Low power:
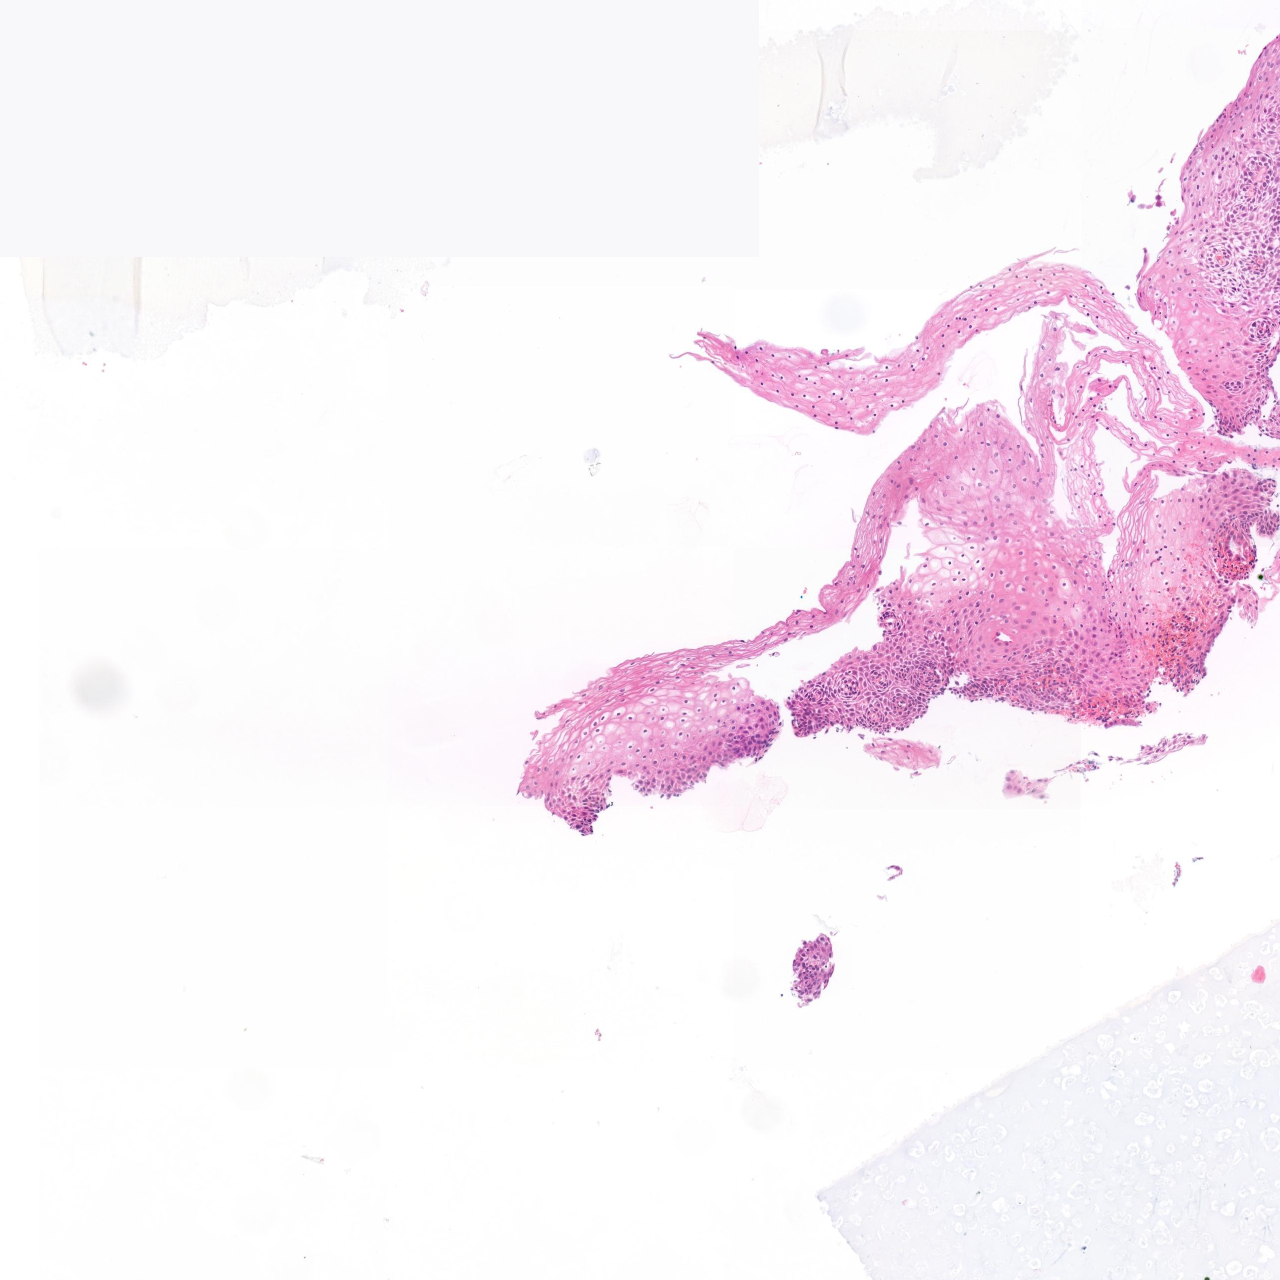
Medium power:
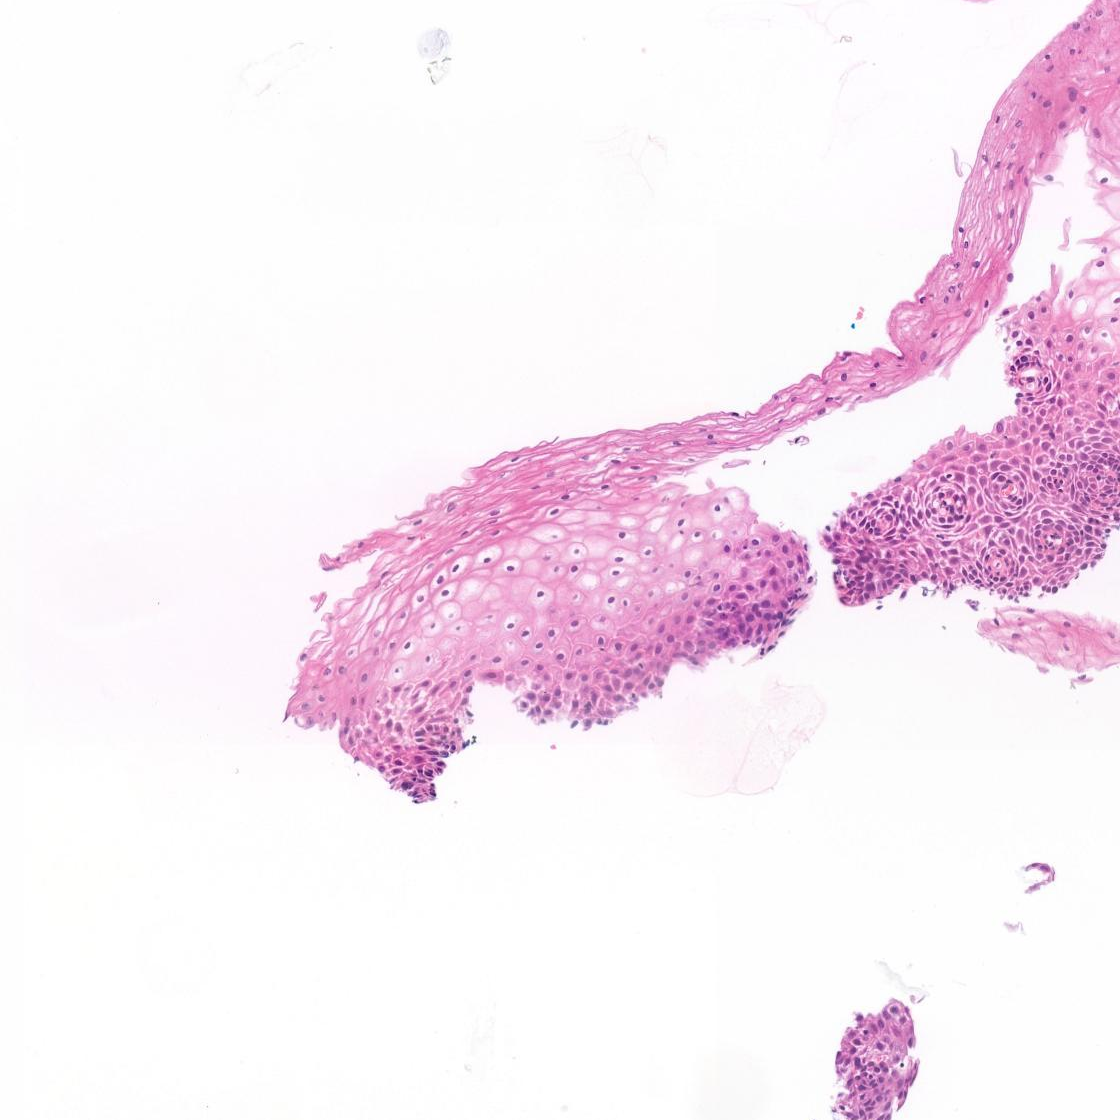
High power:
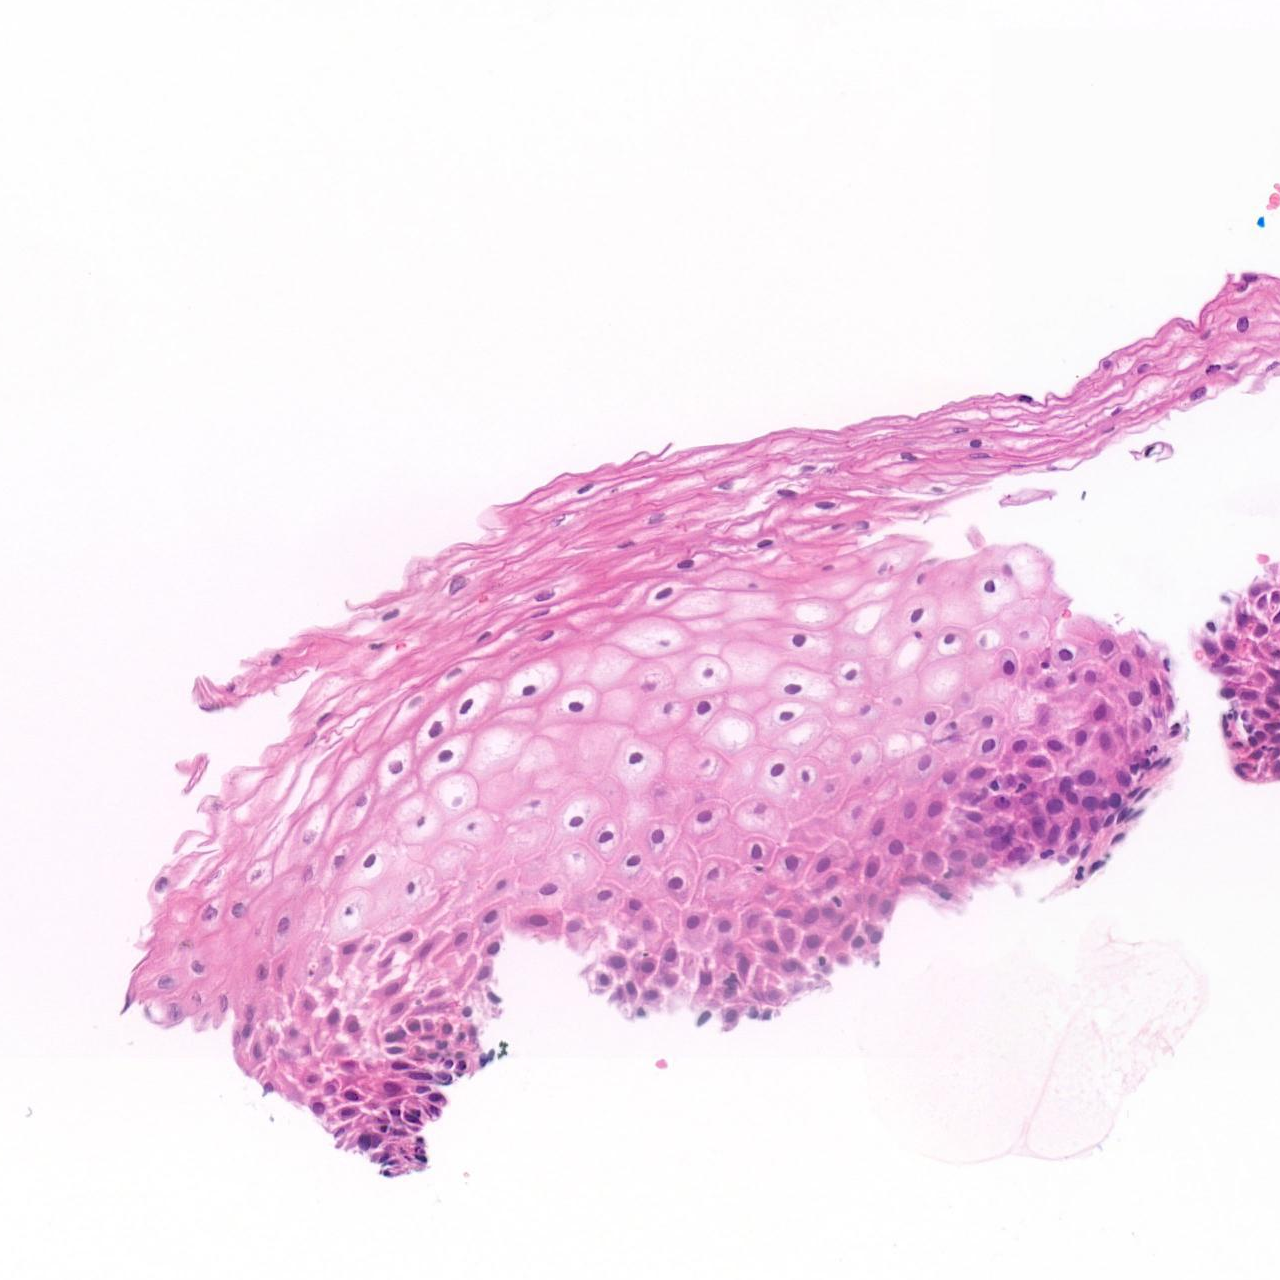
Cervical biopsy.
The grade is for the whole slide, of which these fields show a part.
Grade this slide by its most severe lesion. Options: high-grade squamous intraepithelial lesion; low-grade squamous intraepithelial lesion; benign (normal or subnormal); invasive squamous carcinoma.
Low-grade squamous intraepithelial lesion.